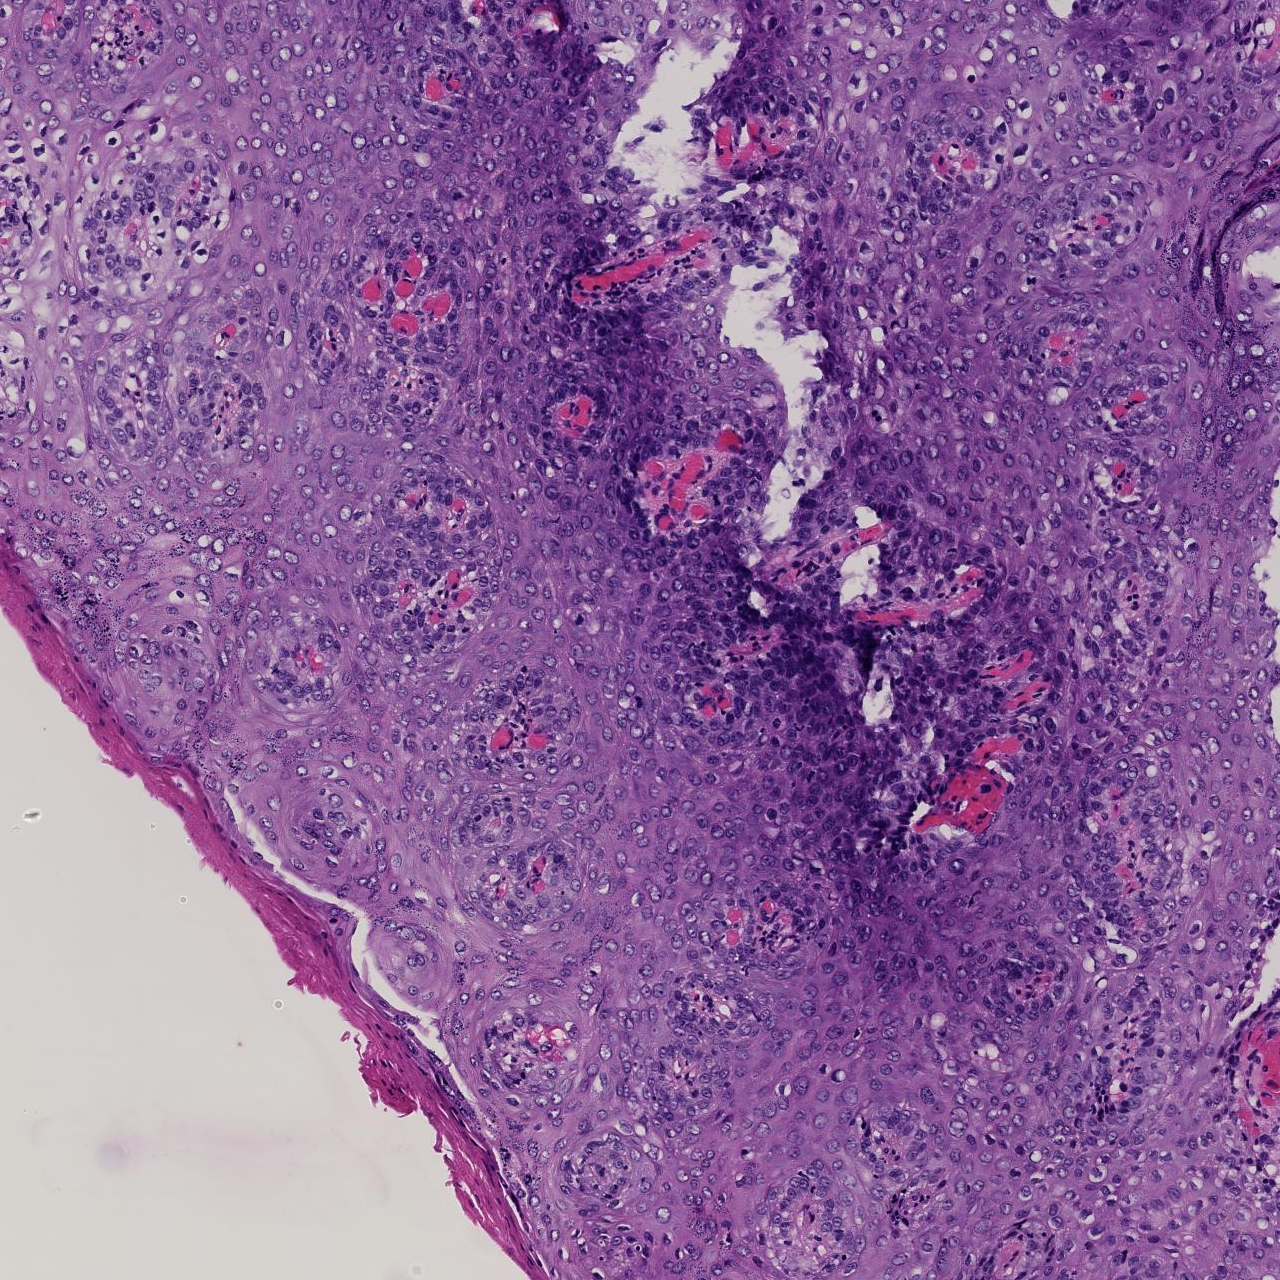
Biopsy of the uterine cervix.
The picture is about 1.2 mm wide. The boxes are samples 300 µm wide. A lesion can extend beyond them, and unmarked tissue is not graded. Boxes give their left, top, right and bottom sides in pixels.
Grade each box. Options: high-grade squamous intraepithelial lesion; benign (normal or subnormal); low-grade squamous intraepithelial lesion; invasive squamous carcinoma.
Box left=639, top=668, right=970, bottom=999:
High-grade squamous intraepithelial lesion.
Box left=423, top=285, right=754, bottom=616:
High-grade squamous intraepithelial lesion.